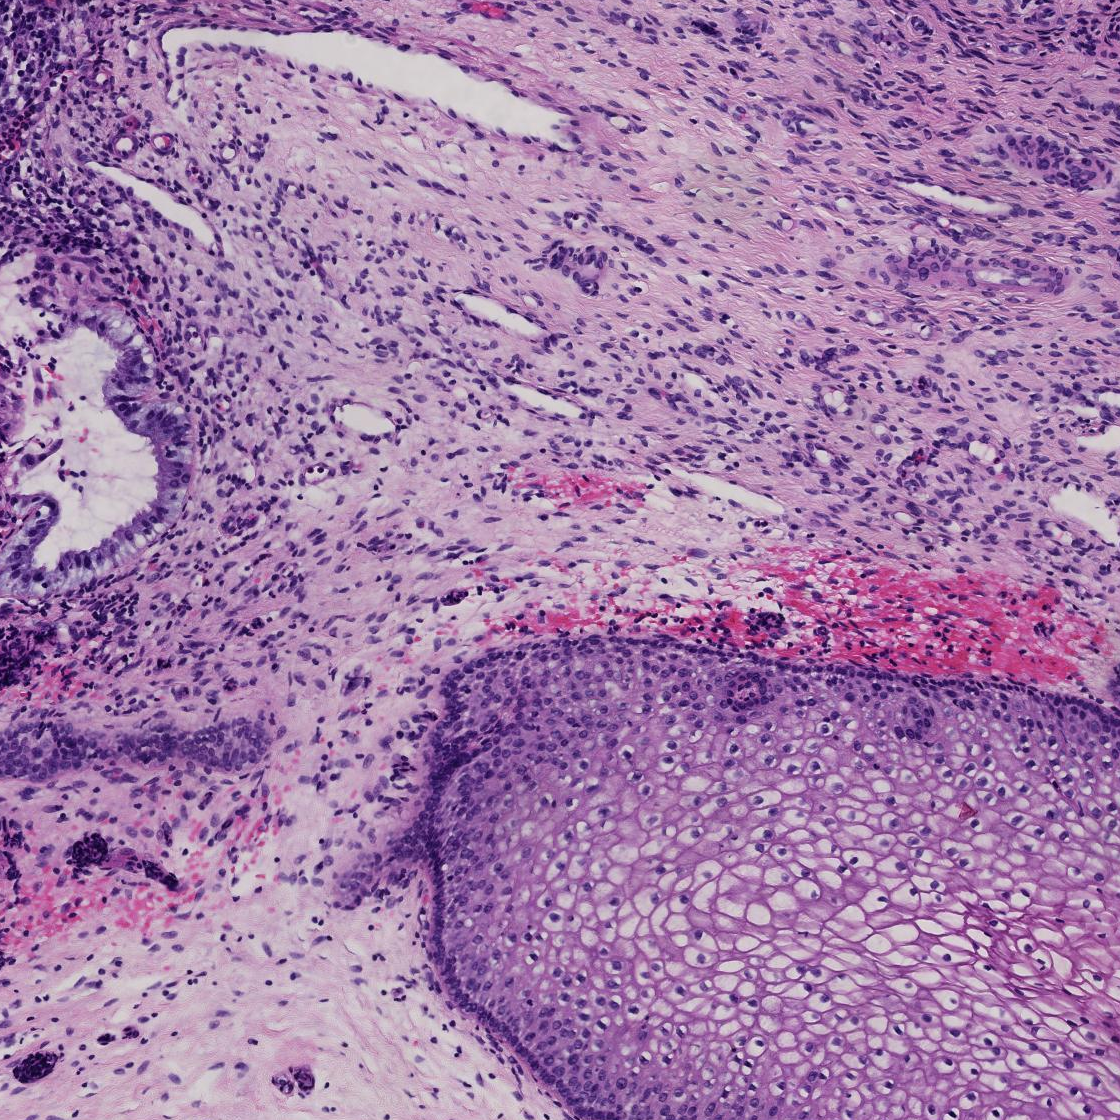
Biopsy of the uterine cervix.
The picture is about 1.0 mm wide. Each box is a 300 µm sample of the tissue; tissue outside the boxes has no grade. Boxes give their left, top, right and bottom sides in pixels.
Benign (normal or subnormal): left=563, top=489, right=895, bottom=821